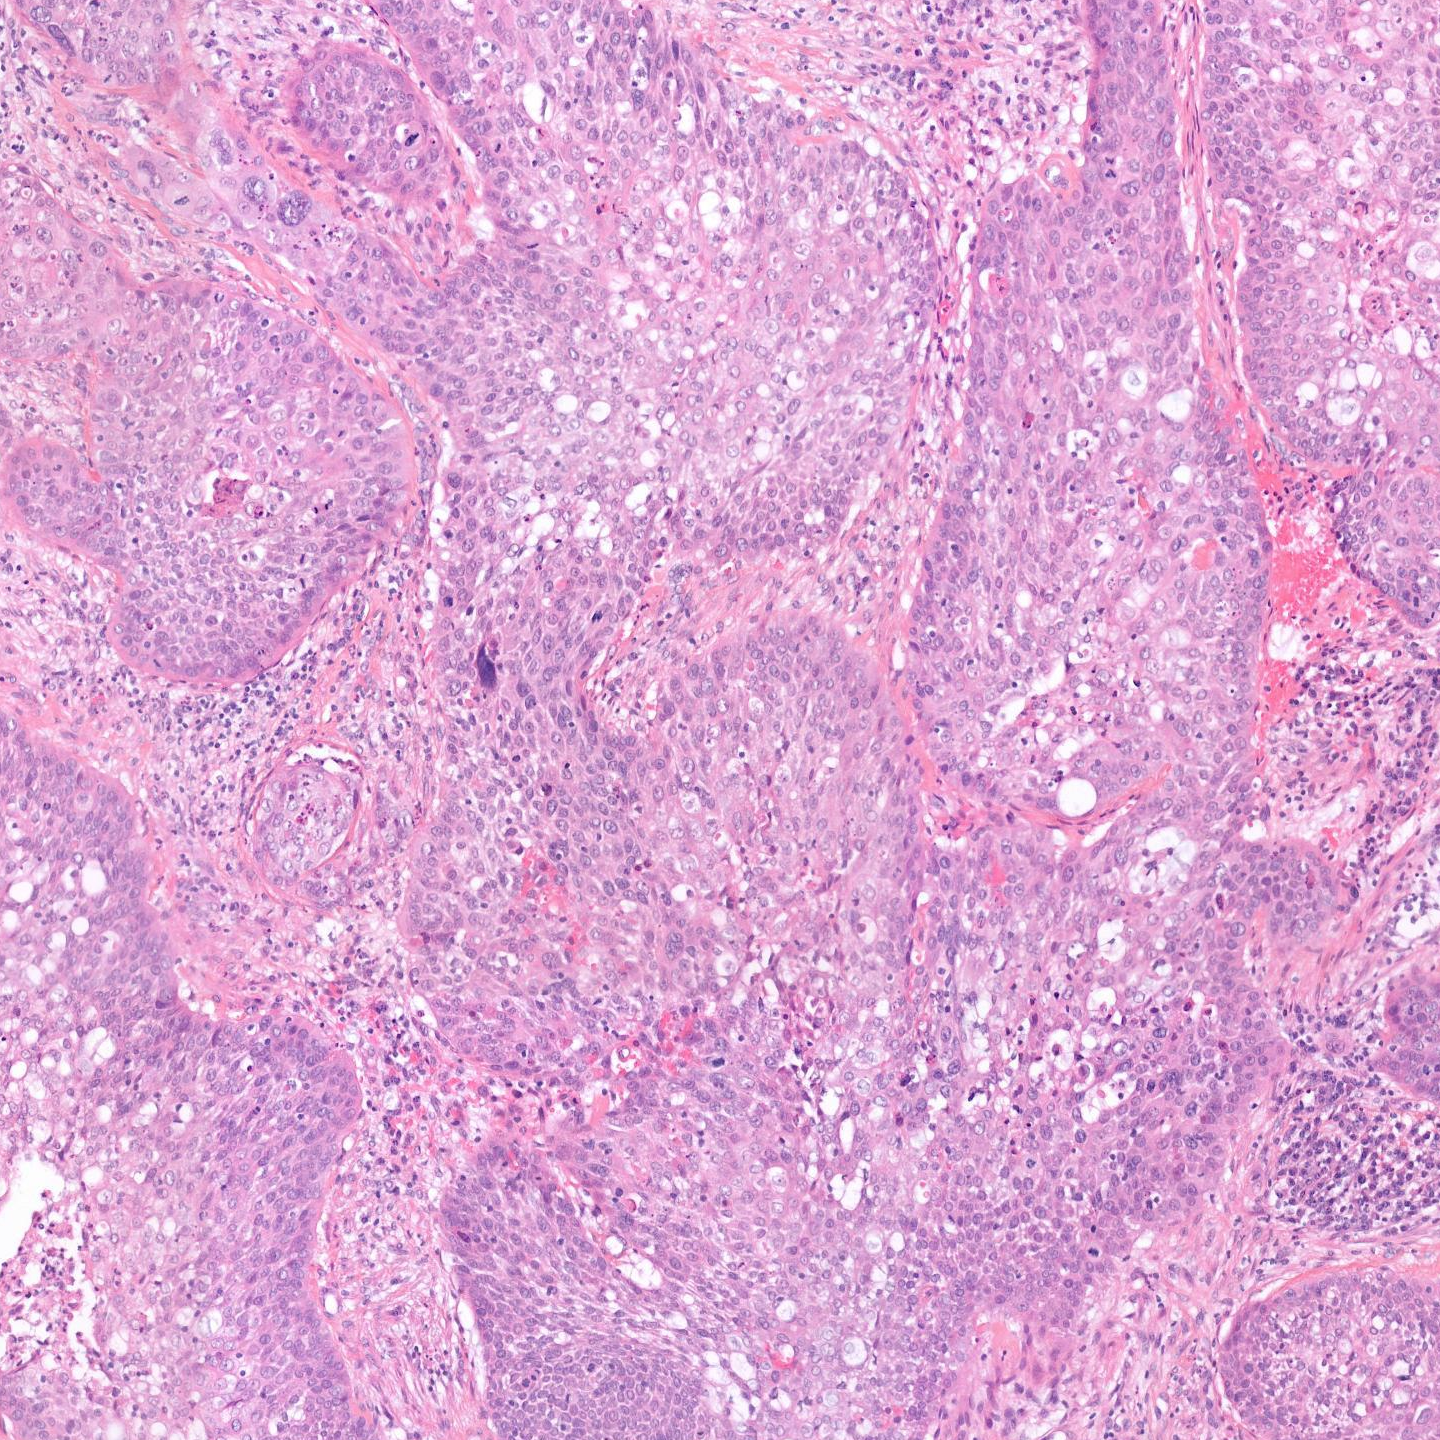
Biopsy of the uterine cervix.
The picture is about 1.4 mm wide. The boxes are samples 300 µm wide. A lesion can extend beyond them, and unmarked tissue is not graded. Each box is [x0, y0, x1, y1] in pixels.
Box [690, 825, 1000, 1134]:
Invasive cancer (squamous carcinoma).